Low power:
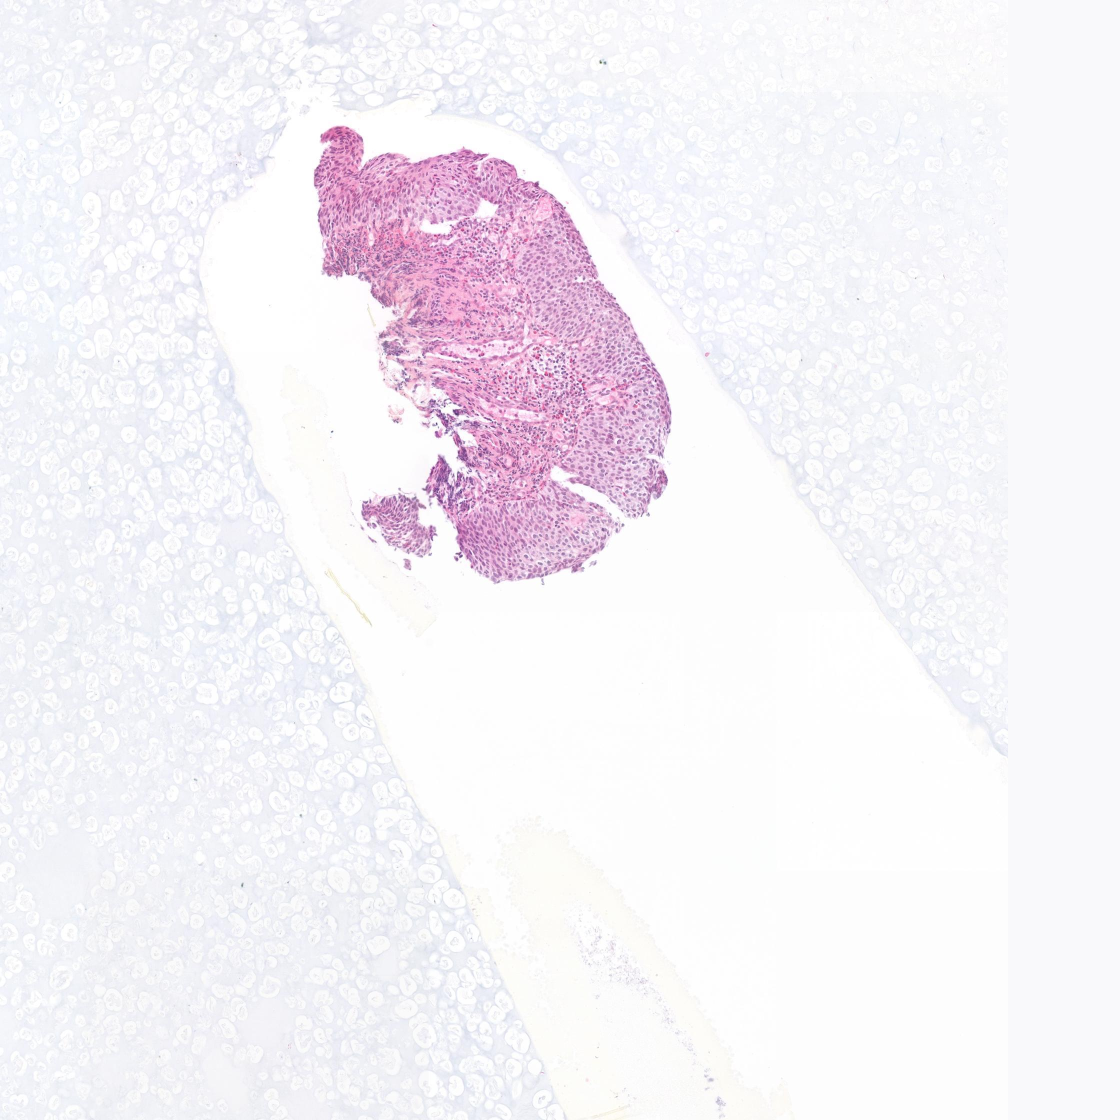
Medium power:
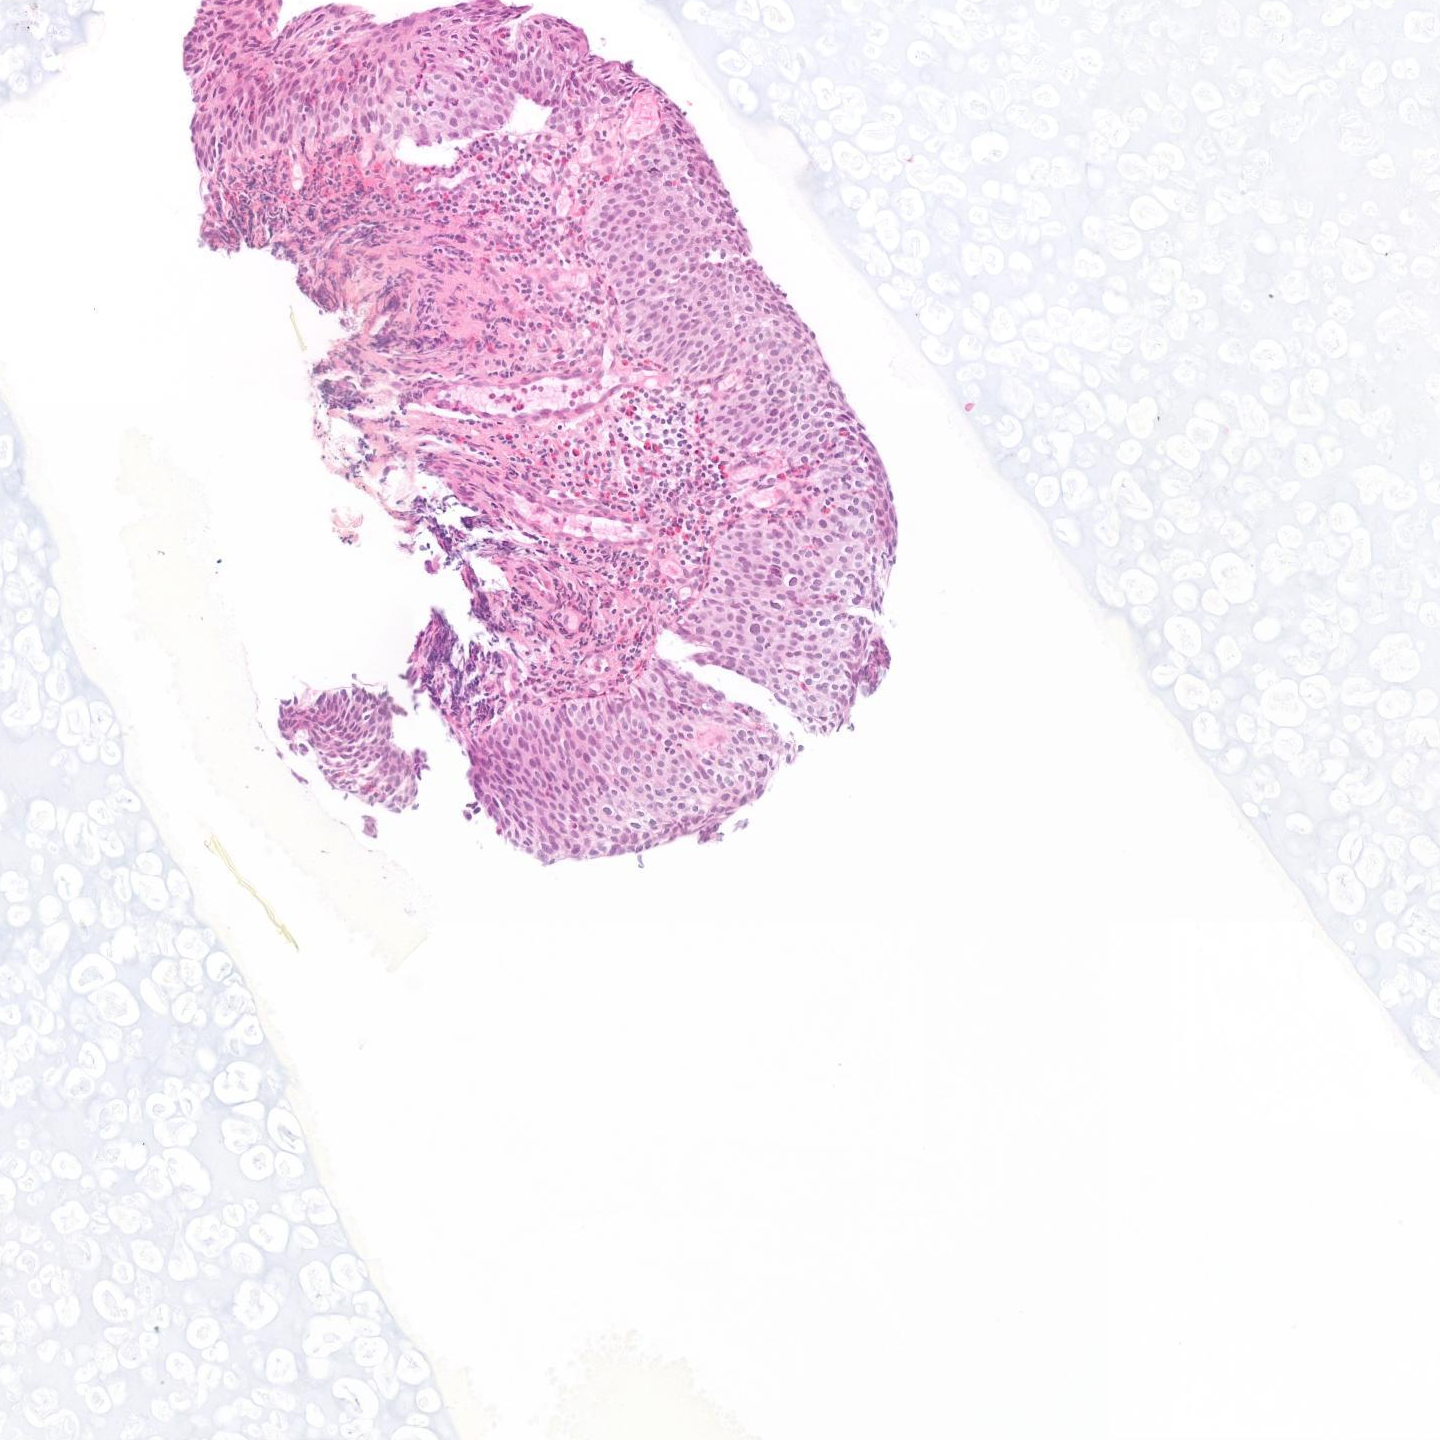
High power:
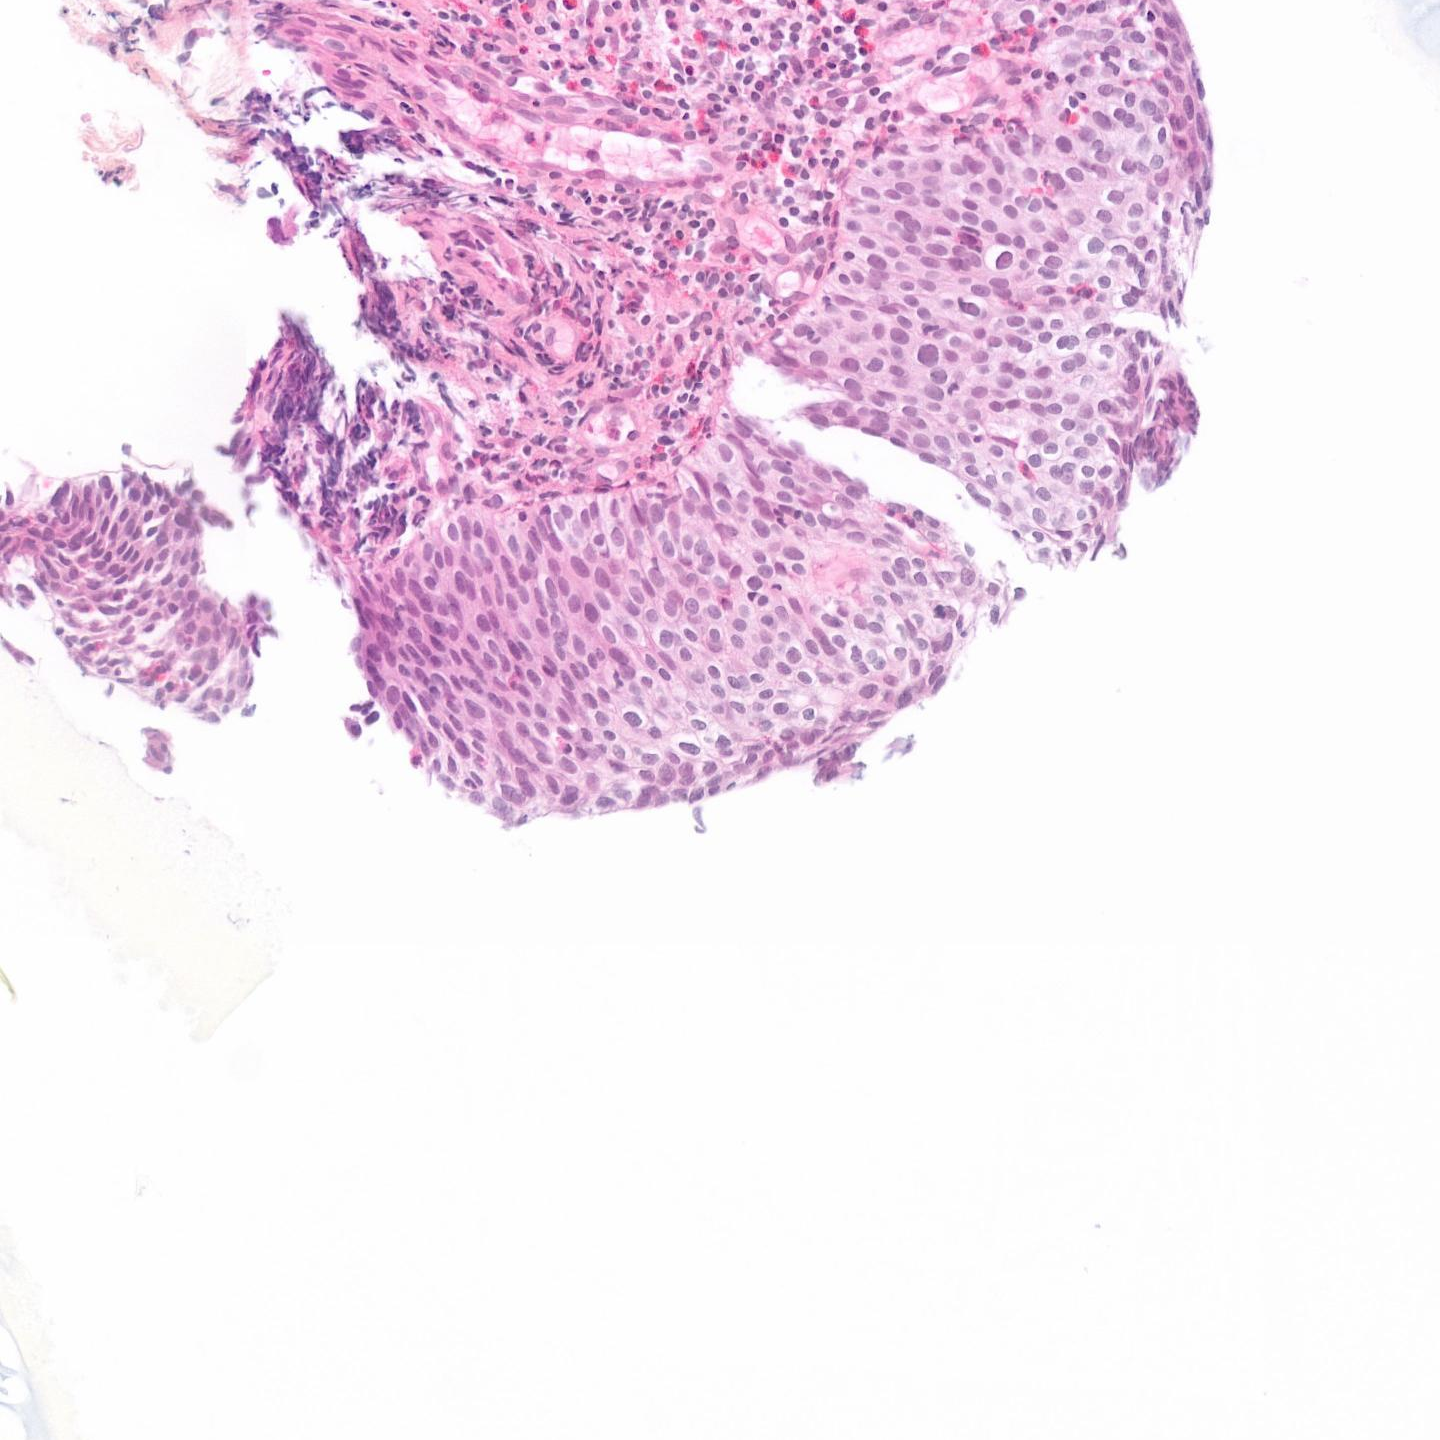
Biopsy of the uterine cervix.
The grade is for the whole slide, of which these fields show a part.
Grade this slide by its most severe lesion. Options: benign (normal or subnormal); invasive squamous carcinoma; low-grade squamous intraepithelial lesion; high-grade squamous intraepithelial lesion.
High-grade squamous intraepithelial lesion.